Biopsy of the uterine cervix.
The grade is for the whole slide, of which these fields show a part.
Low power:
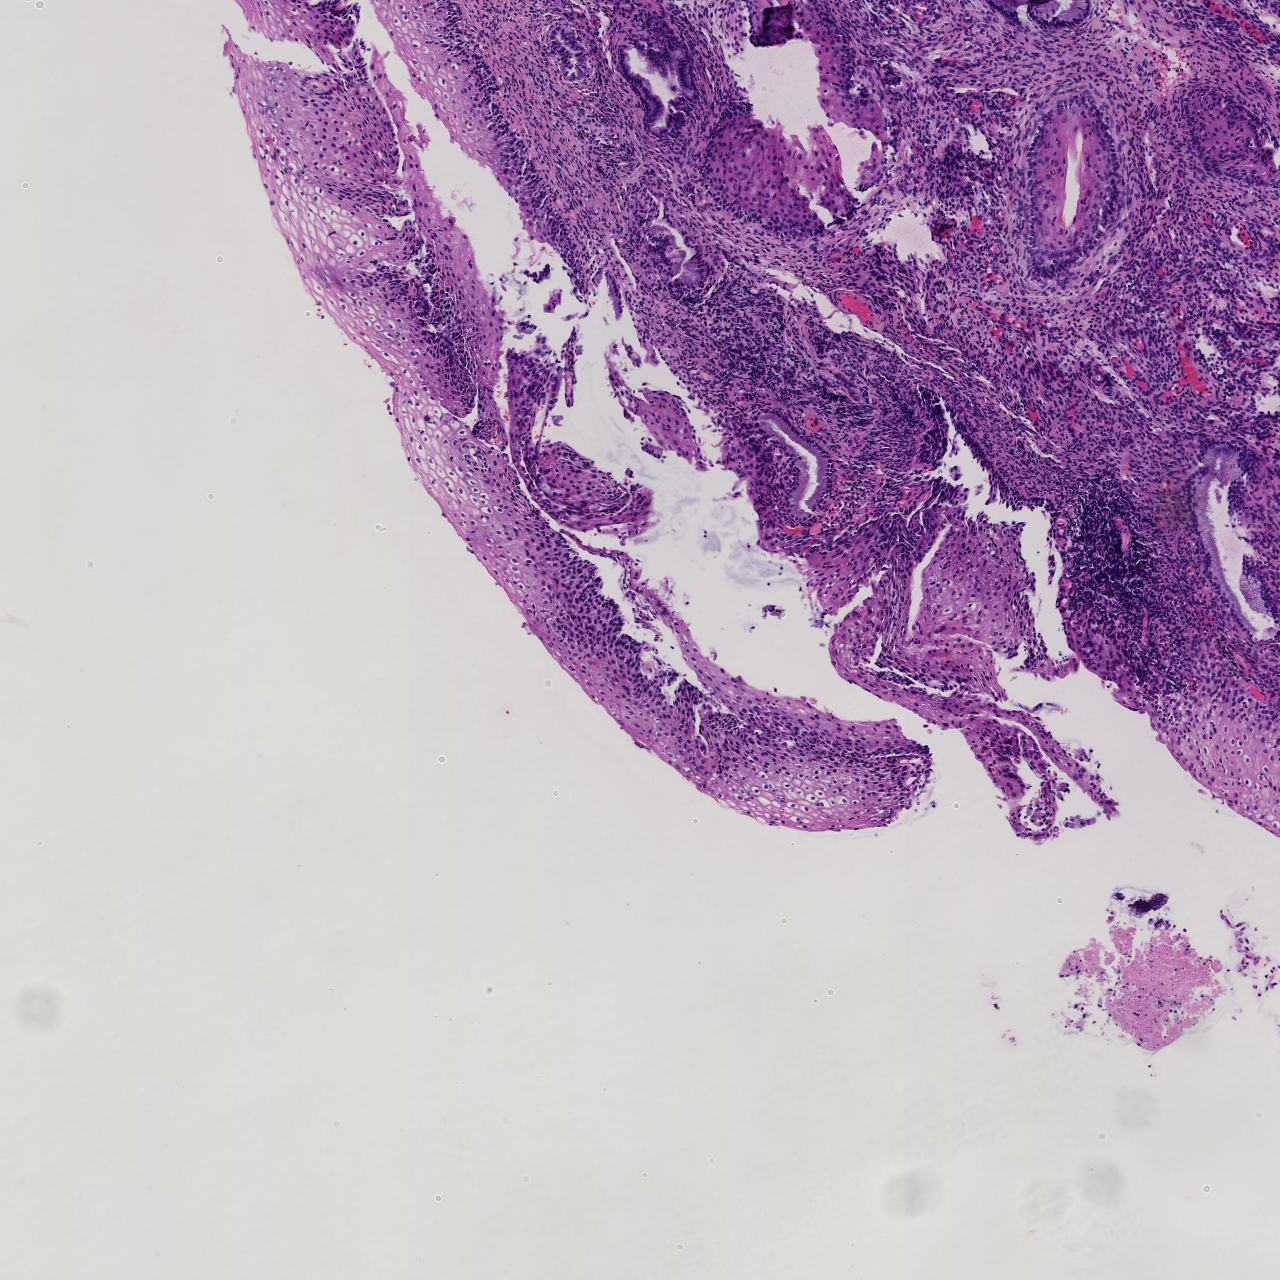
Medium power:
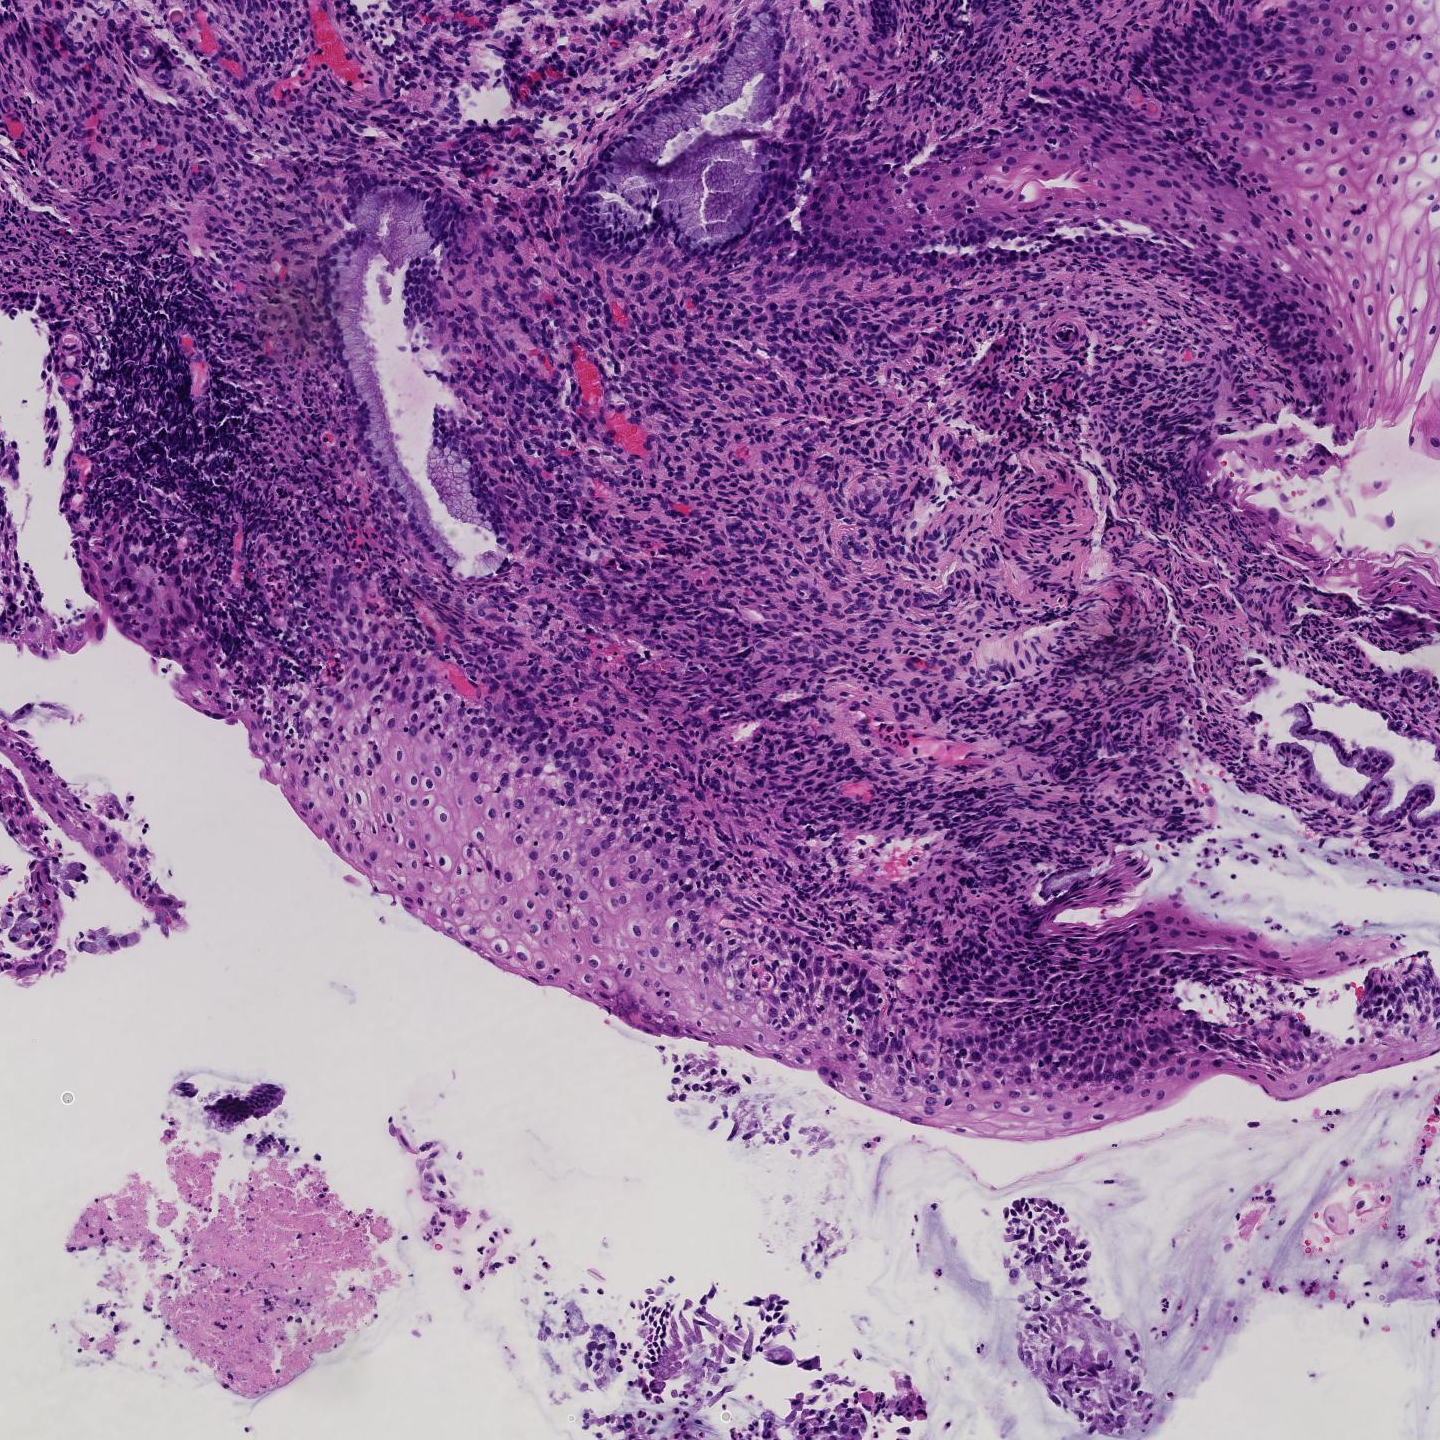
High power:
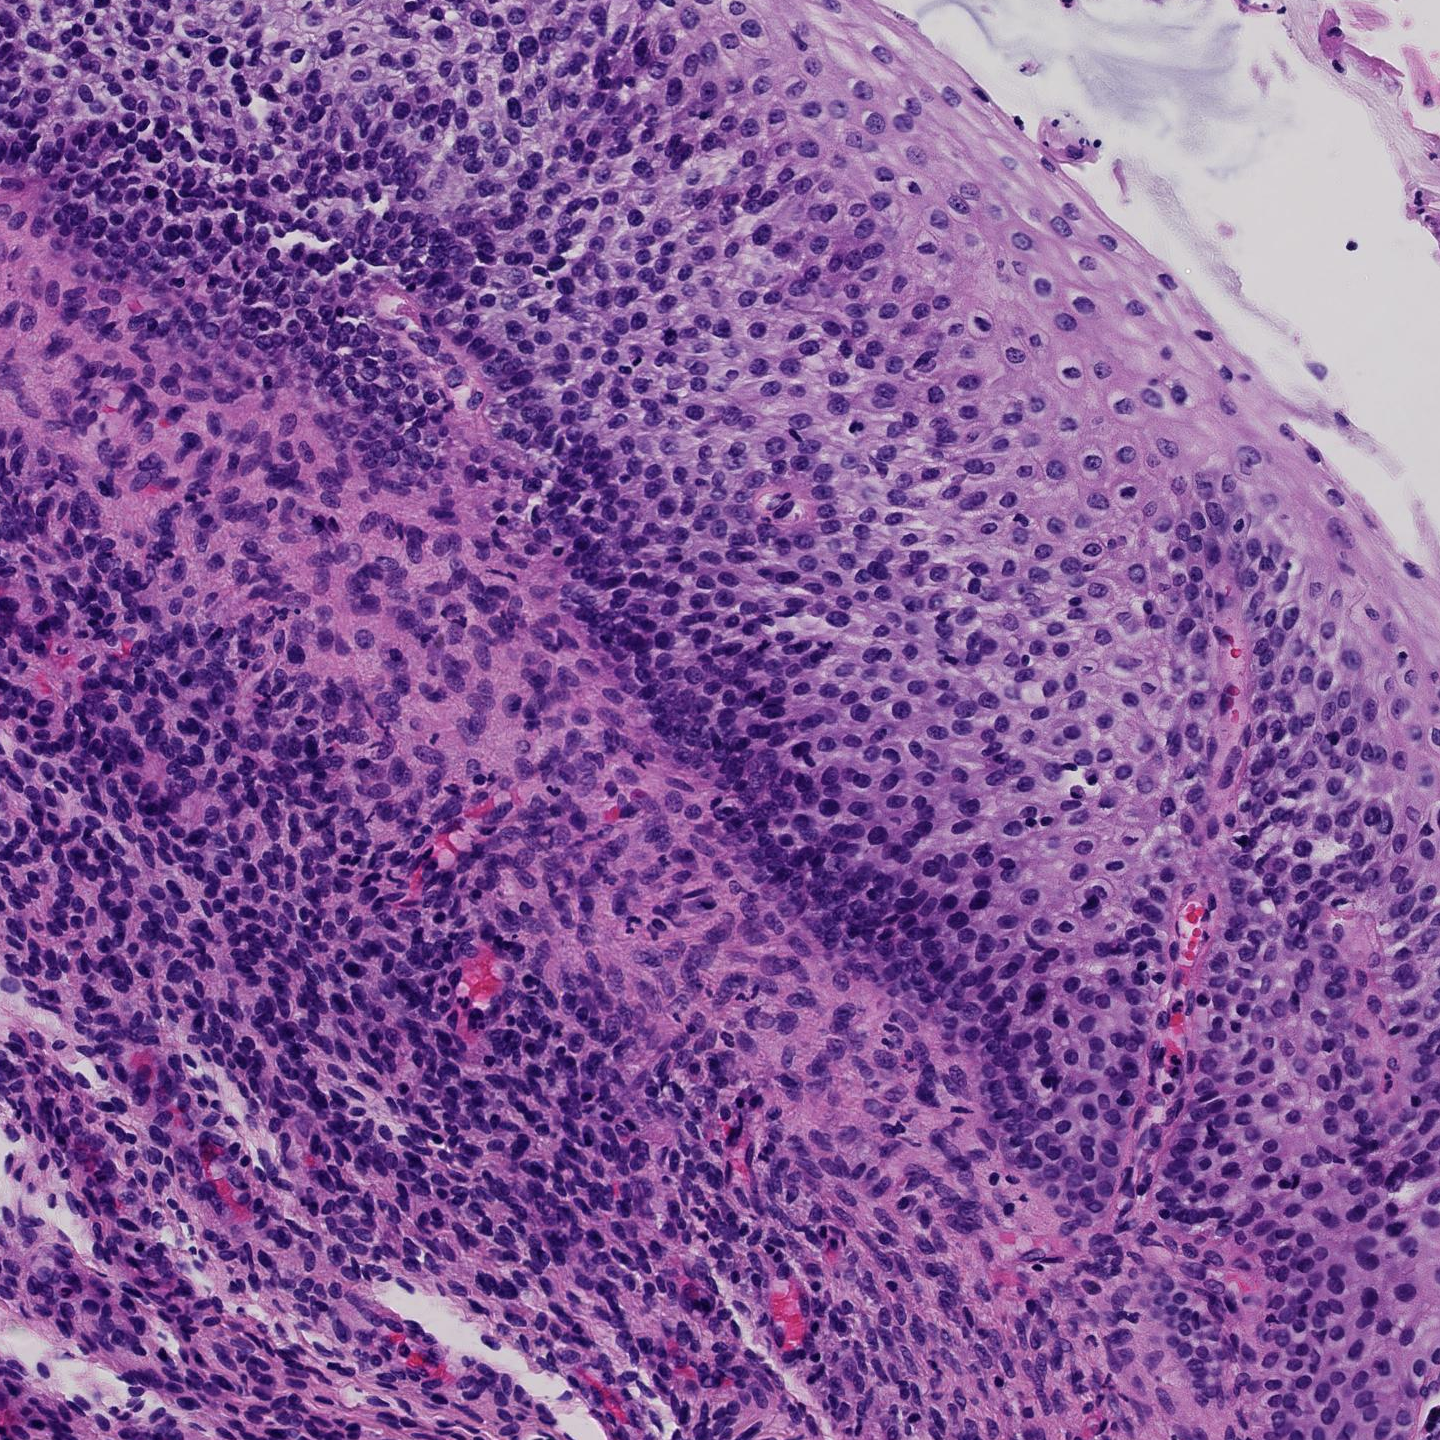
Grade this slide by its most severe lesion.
Most severe finding on the slide: benign (normal or subnormal).